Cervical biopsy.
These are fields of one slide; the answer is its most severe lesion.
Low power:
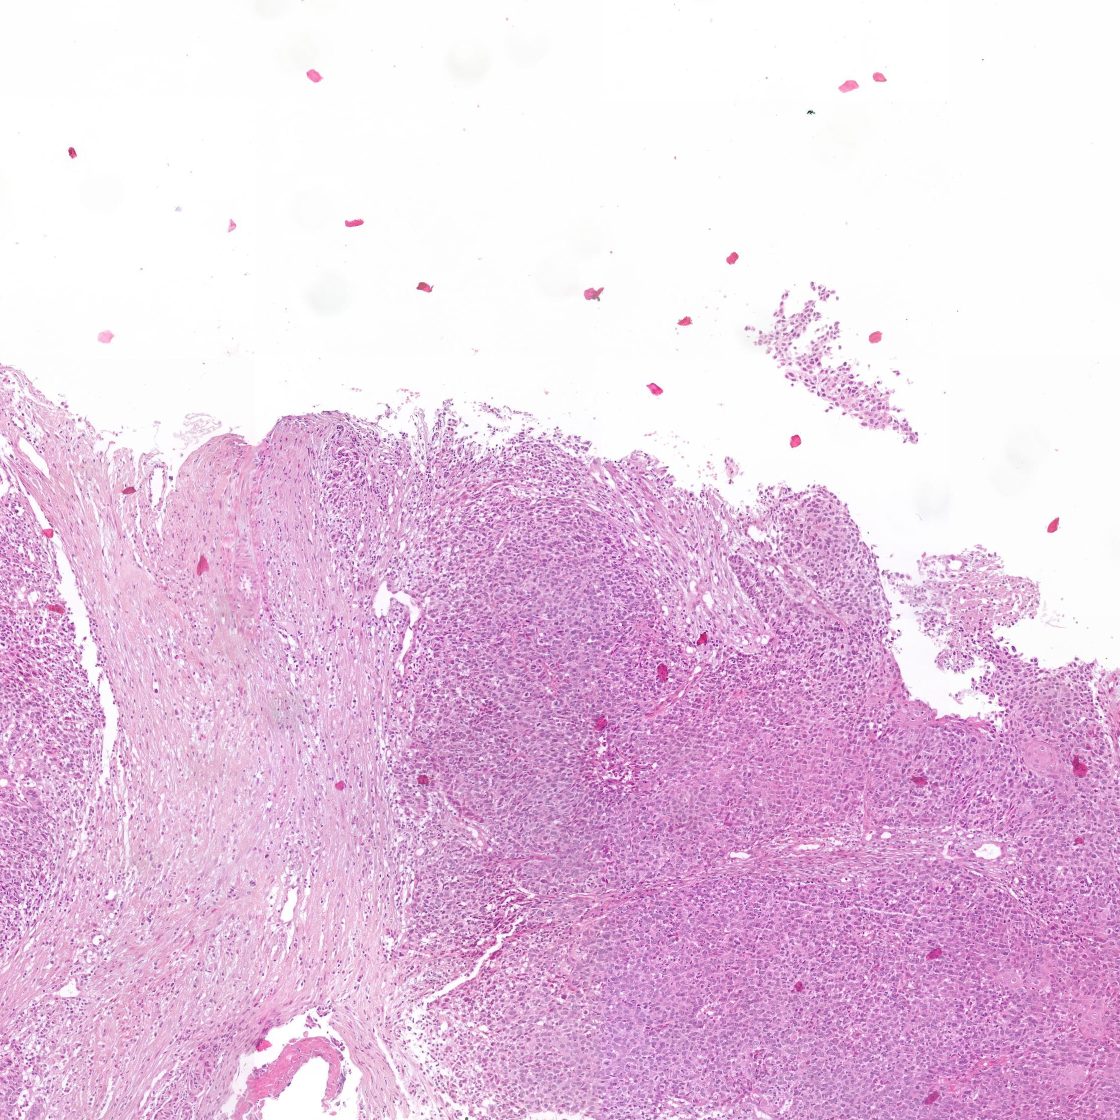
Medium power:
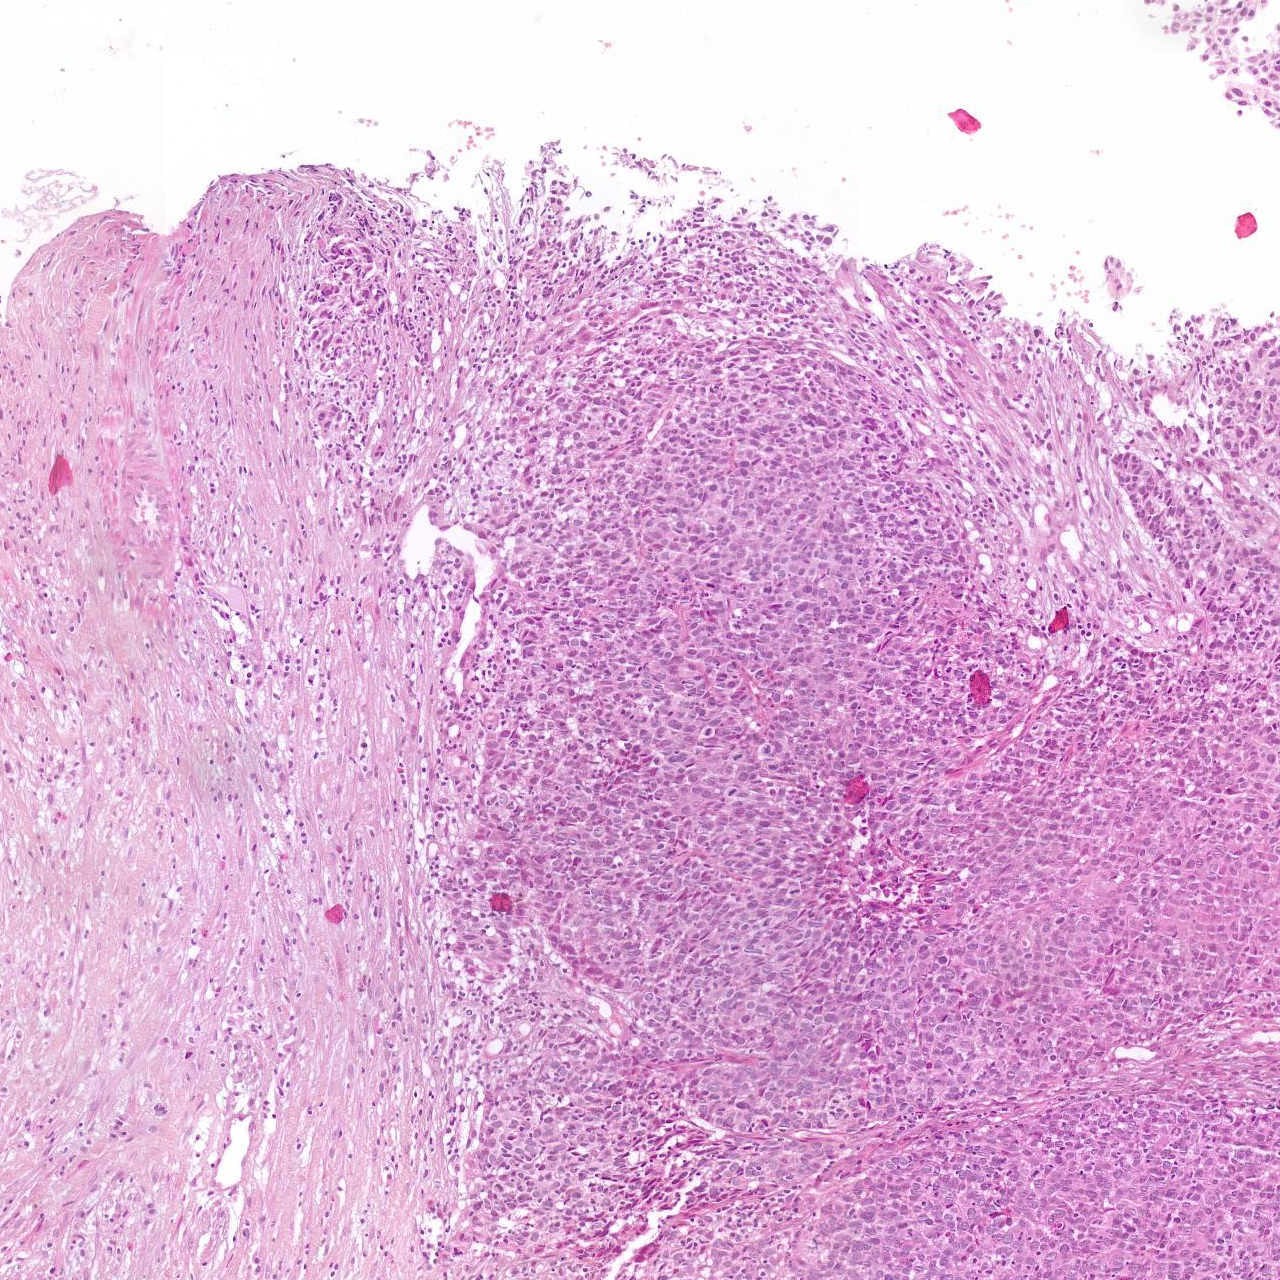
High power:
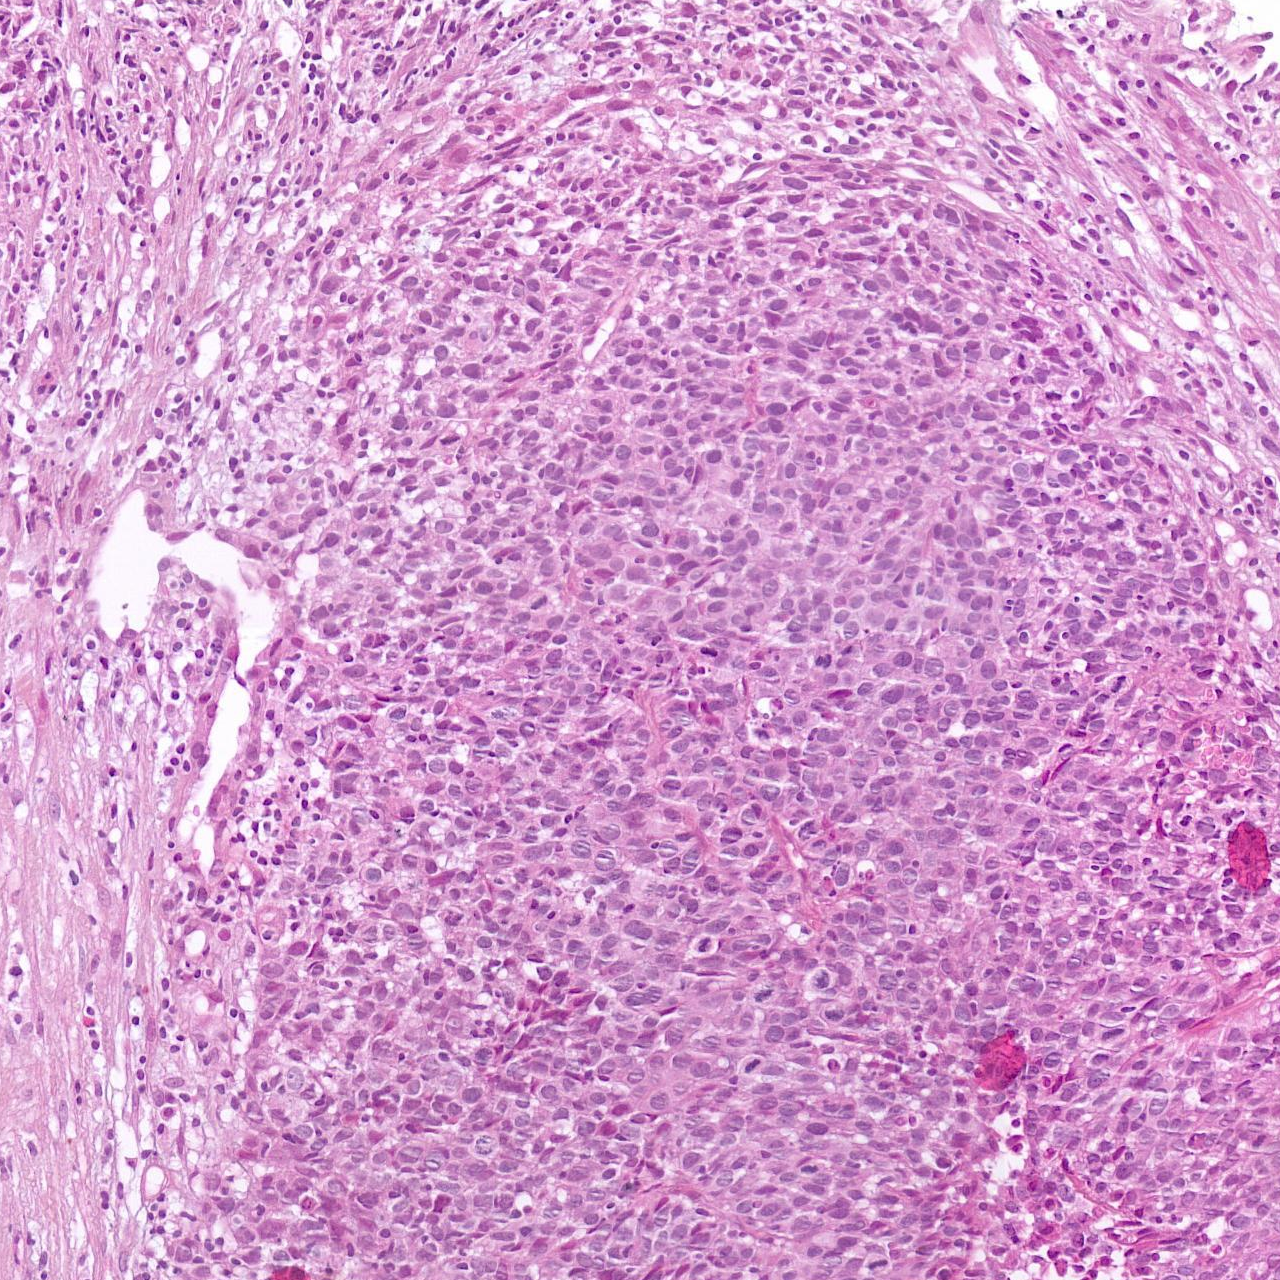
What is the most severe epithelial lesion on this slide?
Most severe finding on the slide: invasive squamous carcinoma.